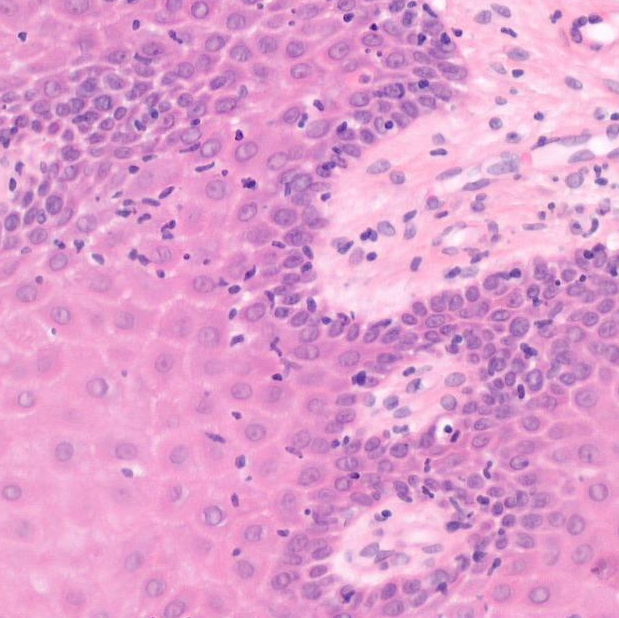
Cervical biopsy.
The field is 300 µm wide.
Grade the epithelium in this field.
Benign (normal or subnormal).